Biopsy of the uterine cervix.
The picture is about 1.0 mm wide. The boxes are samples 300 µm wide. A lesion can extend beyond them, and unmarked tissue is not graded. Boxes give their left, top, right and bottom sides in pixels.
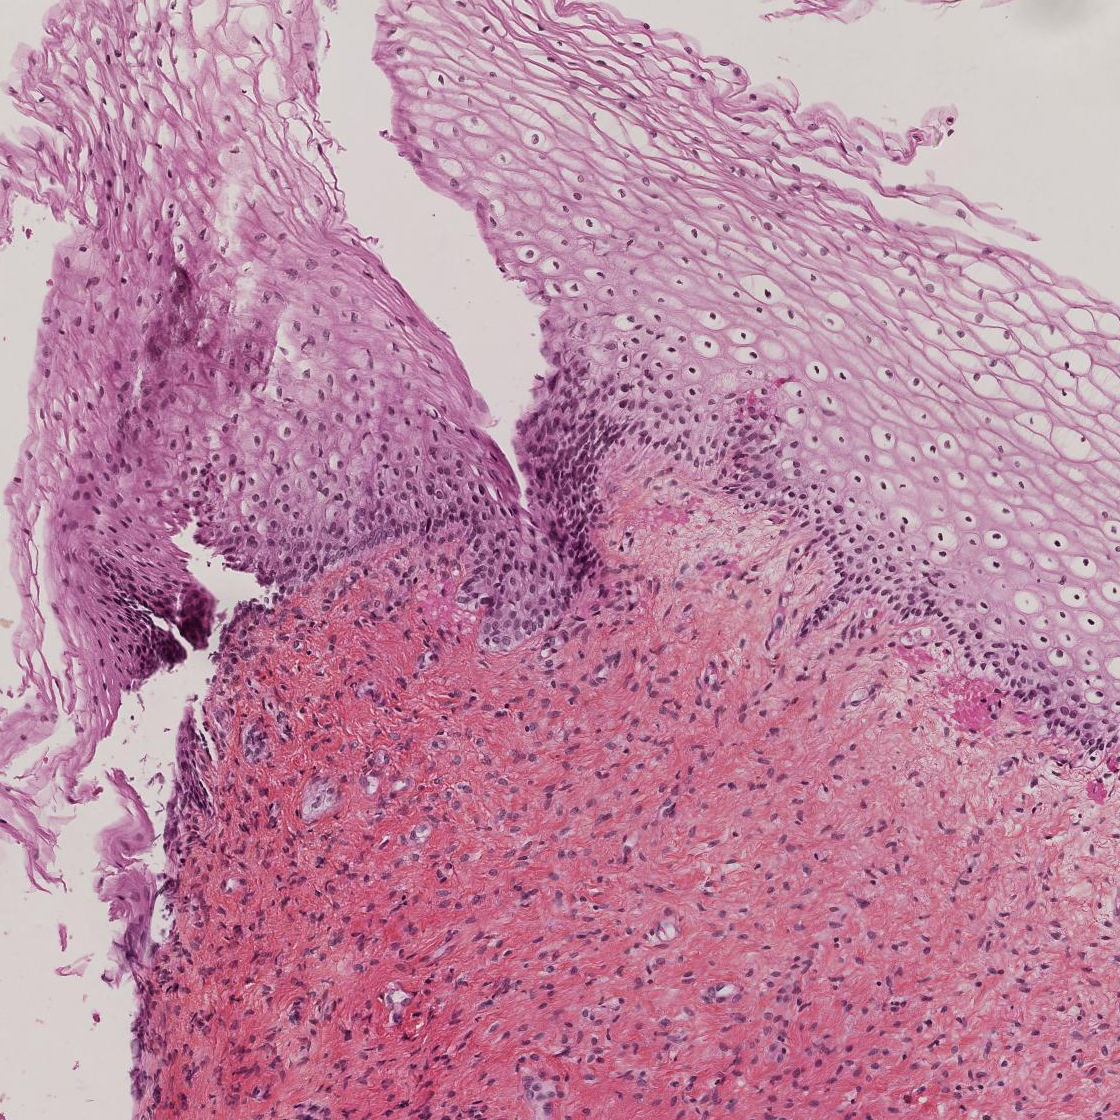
Benign (normal or subnormal): left=184, top=398, right=515, bottom=729; left=676, top=437, right=1008, bottom=769